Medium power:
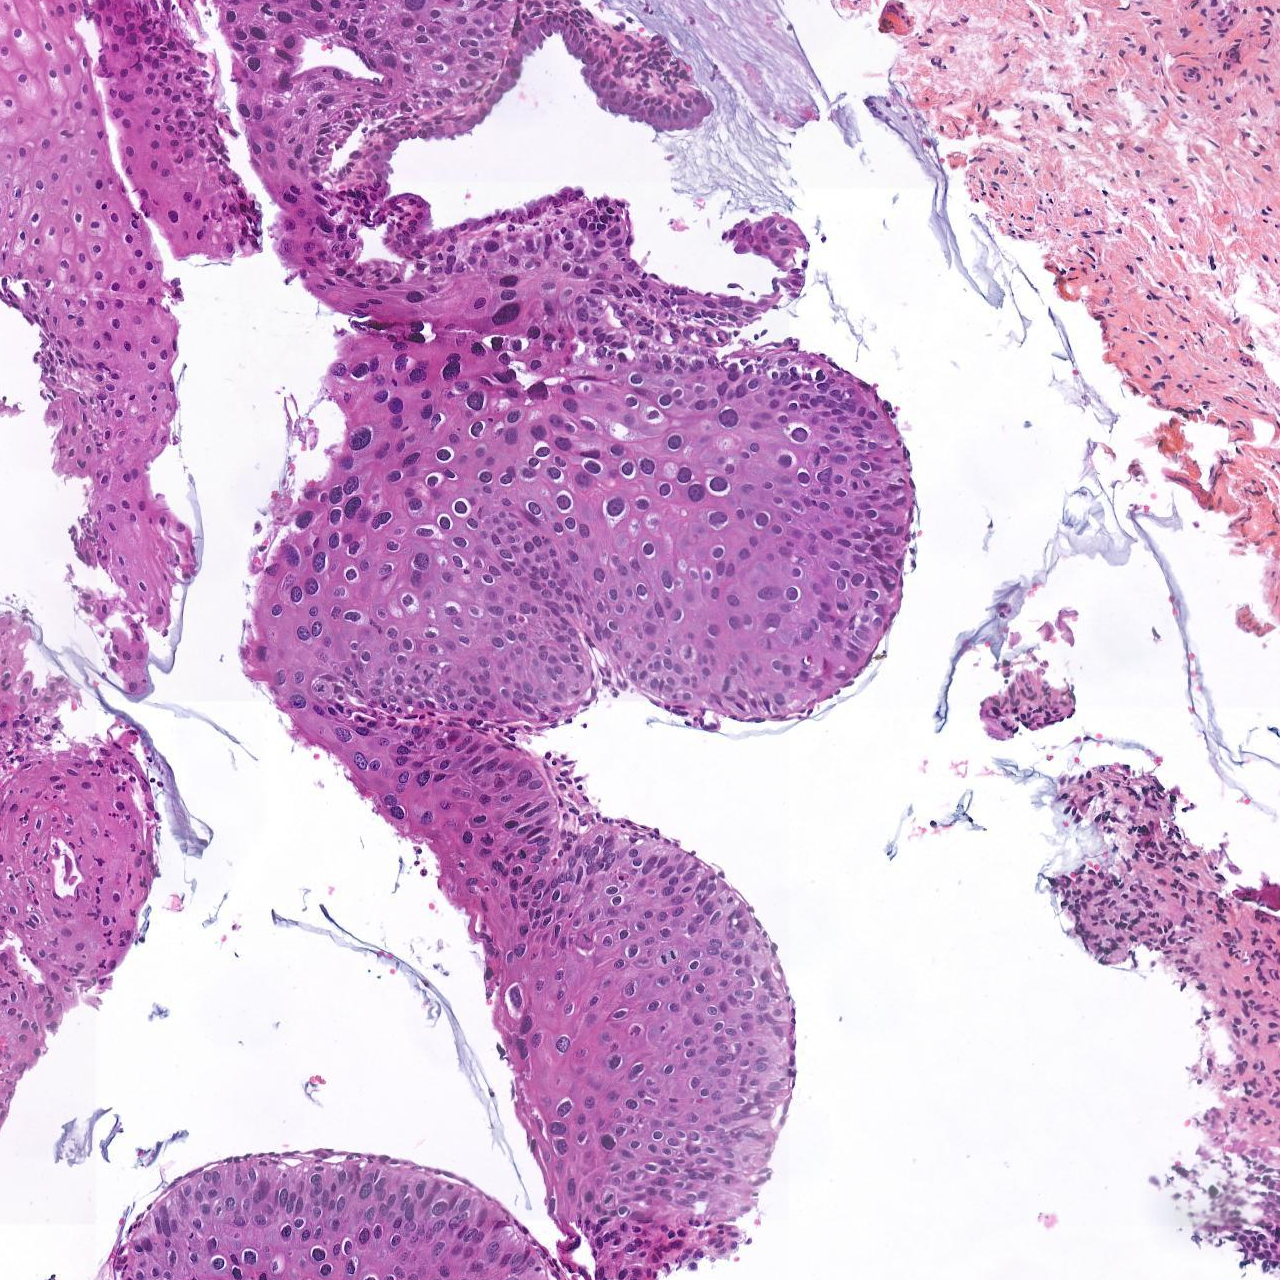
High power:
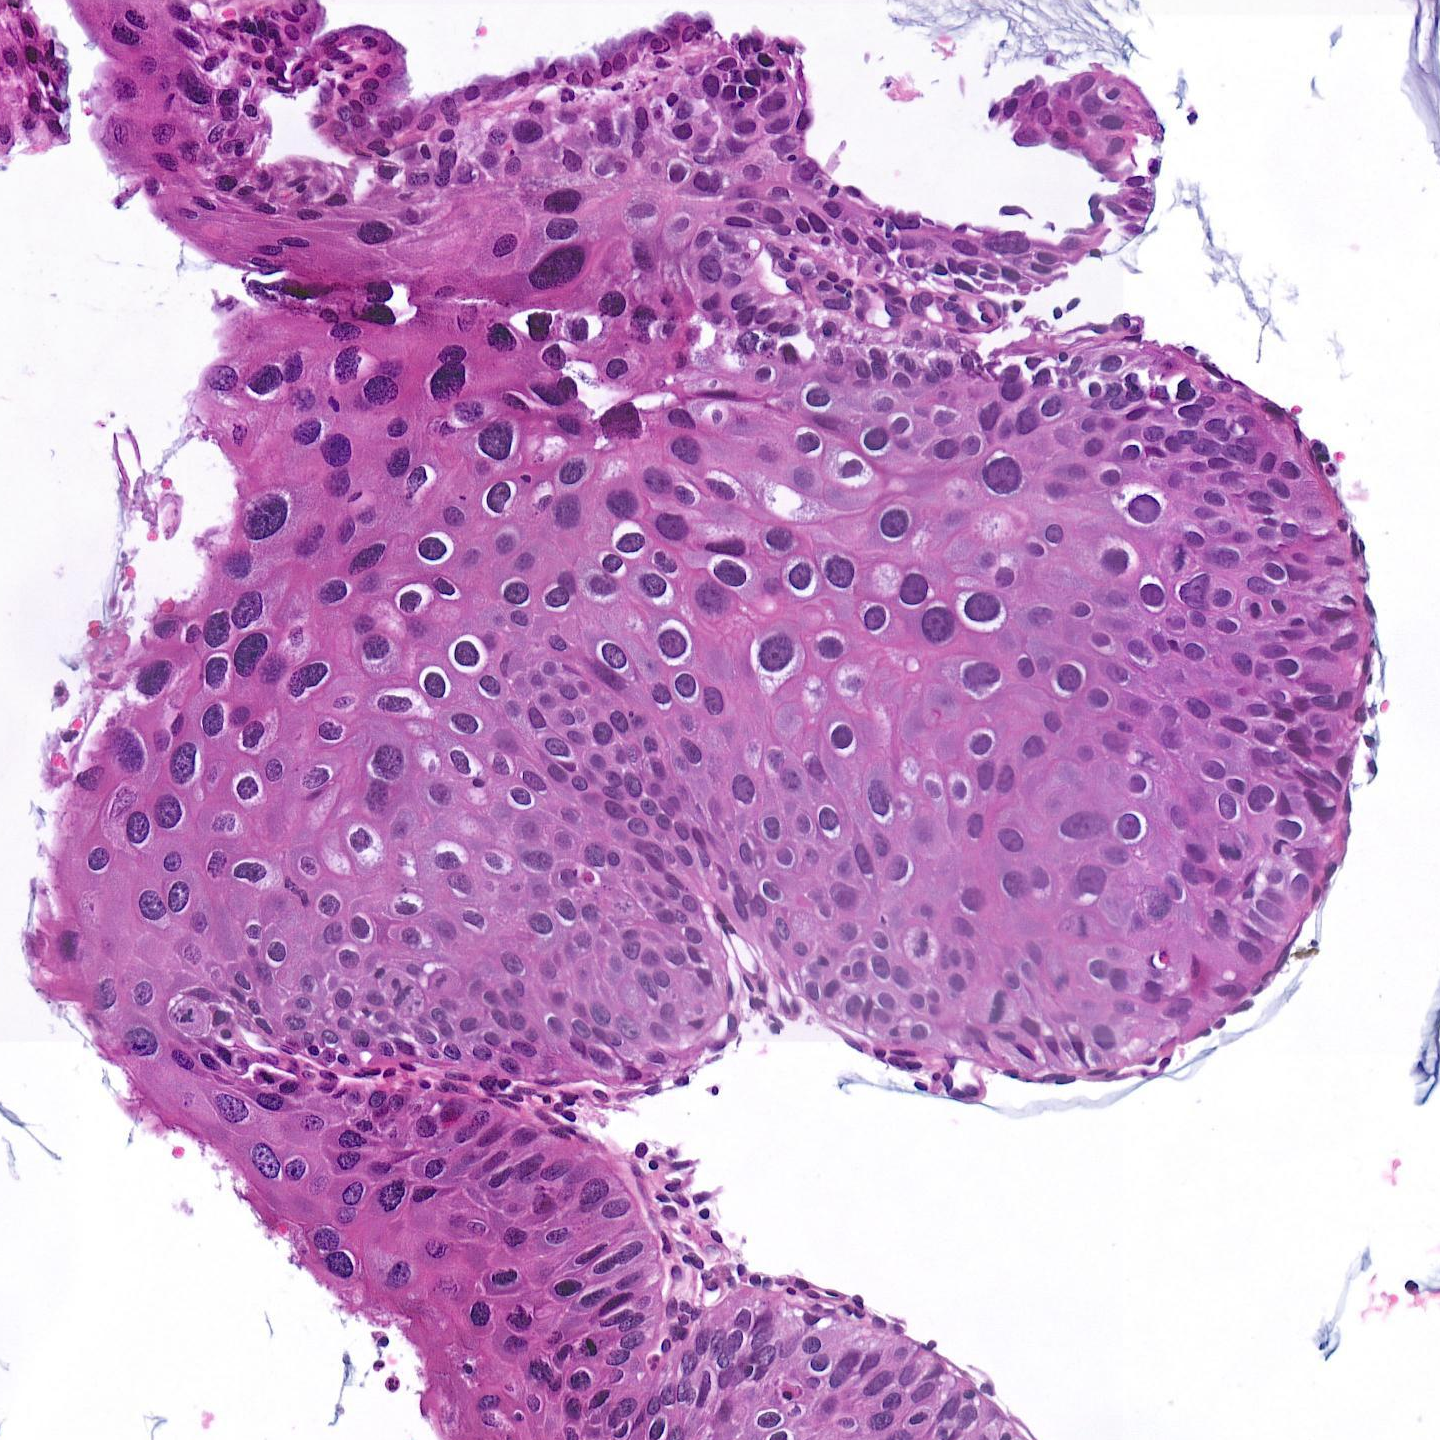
Cervical biopsy.
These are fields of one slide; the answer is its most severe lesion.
Most severe finding on the slide: HSIL (high-grade squamous intraepithelial lesion).